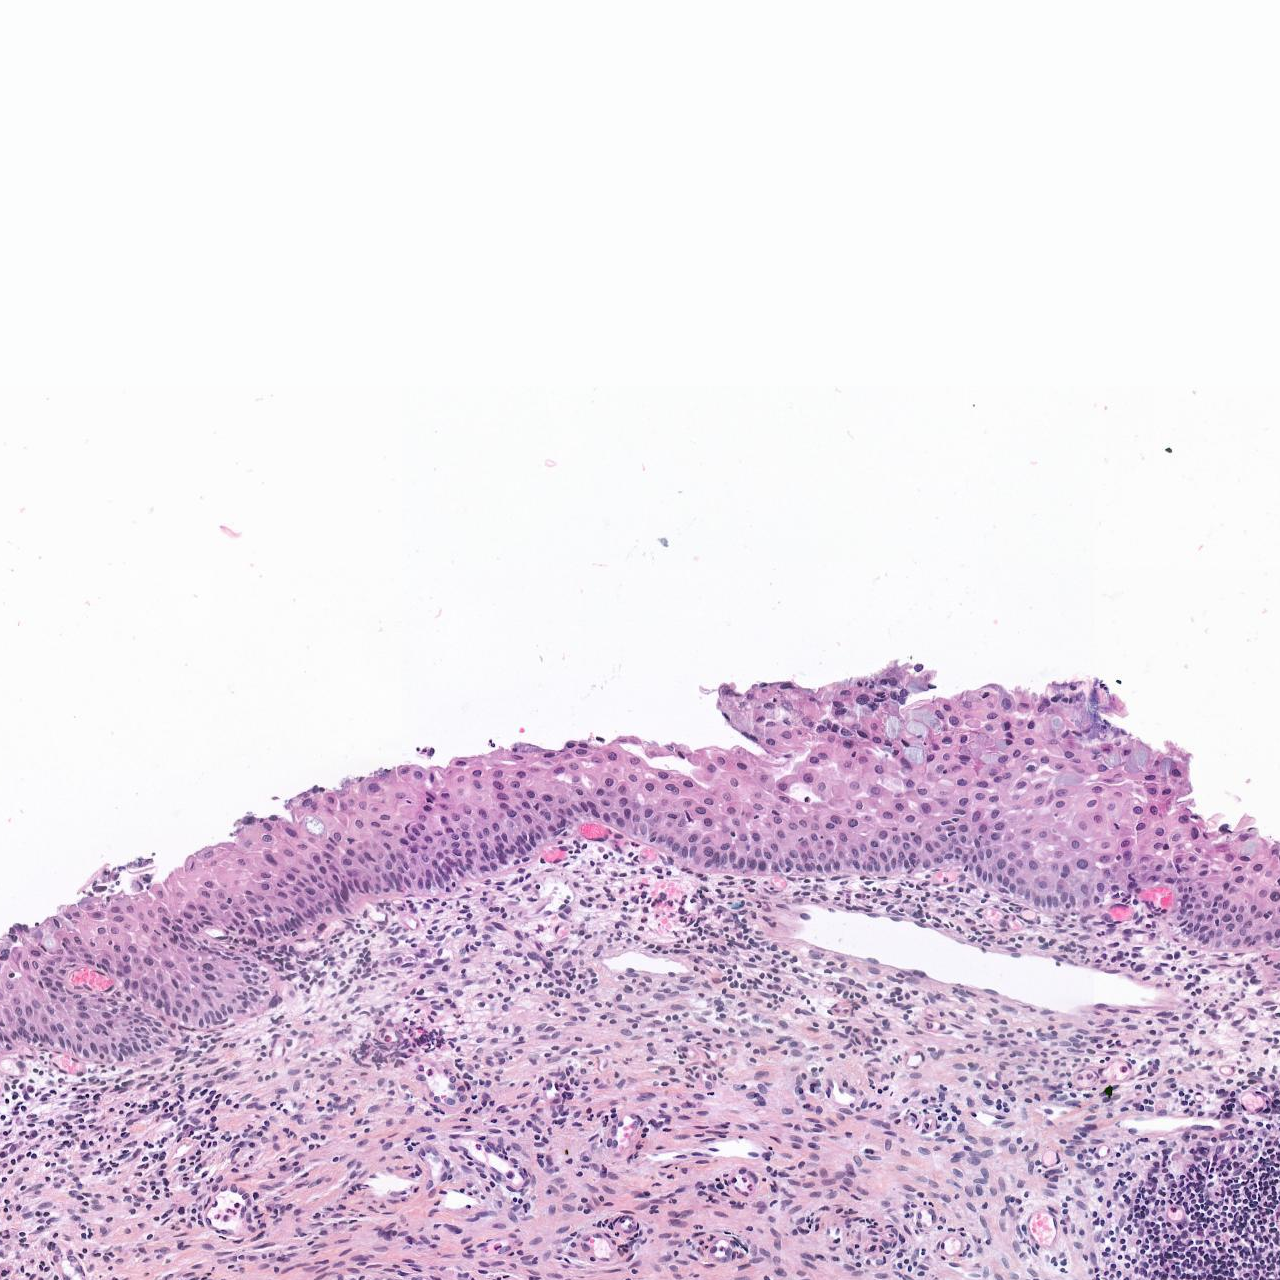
Biopsy of the uterine cervix.
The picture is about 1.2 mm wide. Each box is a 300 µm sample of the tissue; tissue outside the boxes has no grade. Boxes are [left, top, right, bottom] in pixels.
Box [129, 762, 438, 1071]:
Benign (normal or subnormal).
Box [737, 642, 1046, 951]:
Benign (normal or subnormal).